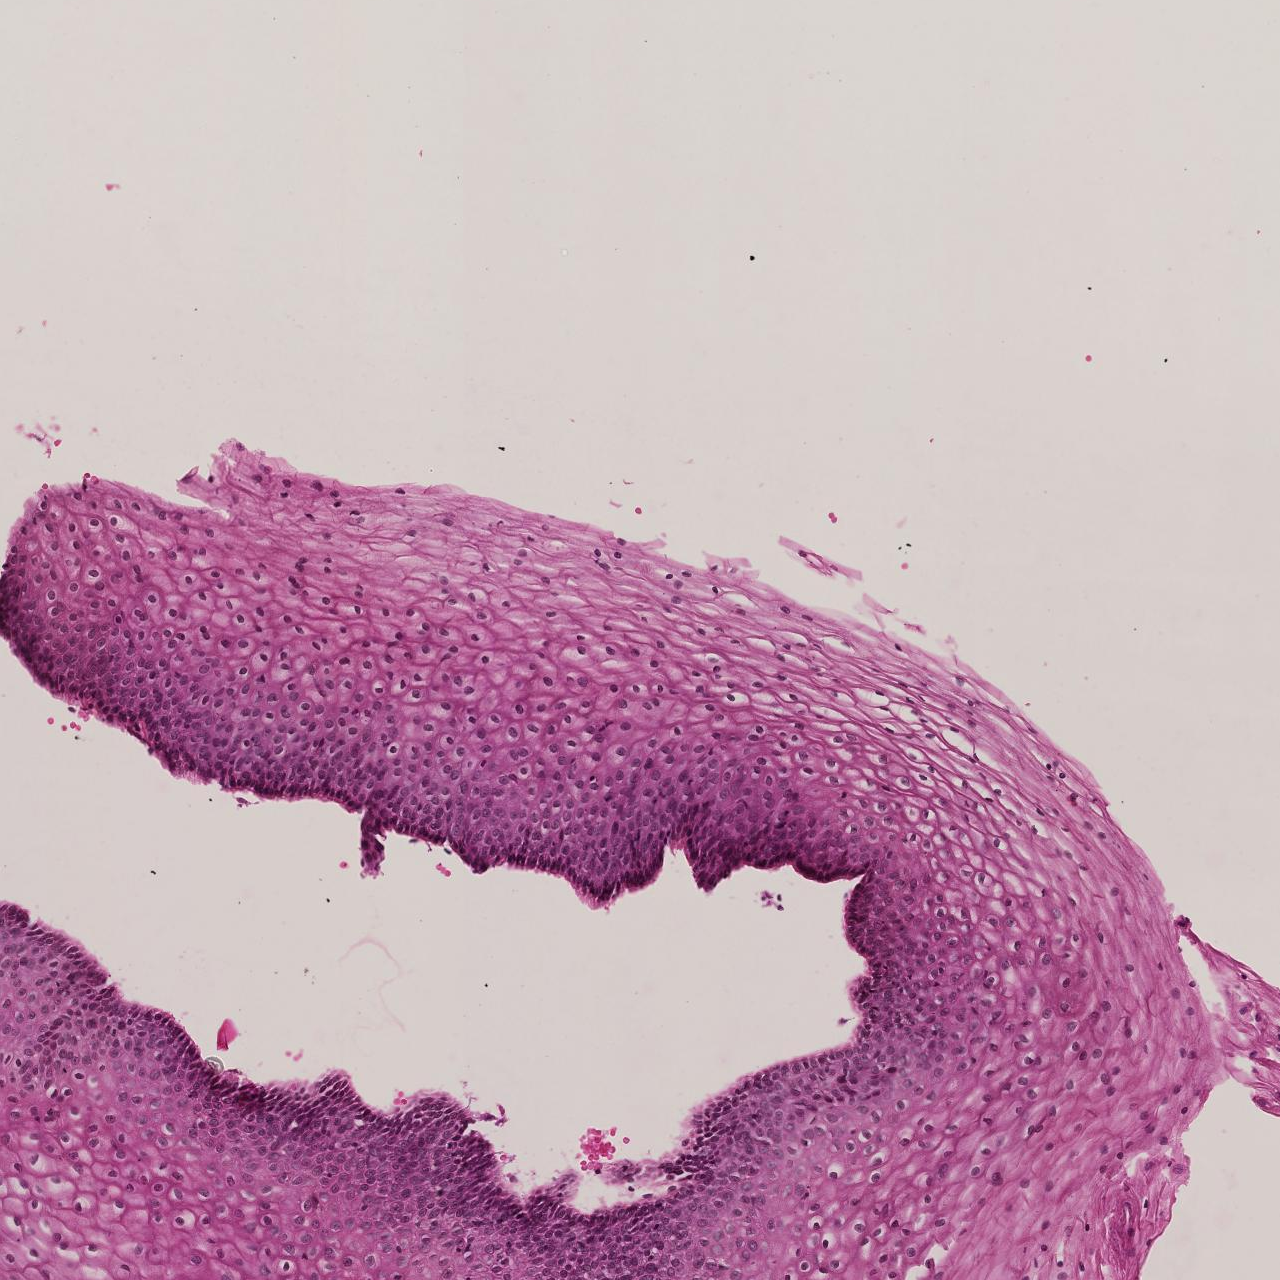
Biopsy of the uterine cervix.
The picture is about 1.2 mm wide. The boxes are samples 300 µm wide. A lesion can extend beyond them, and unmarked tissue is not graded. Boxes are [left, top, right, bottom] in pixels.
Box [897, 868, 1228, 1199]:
Benign (normal or subnormal).
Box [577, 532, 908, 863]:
Benign (normal or subnormal).